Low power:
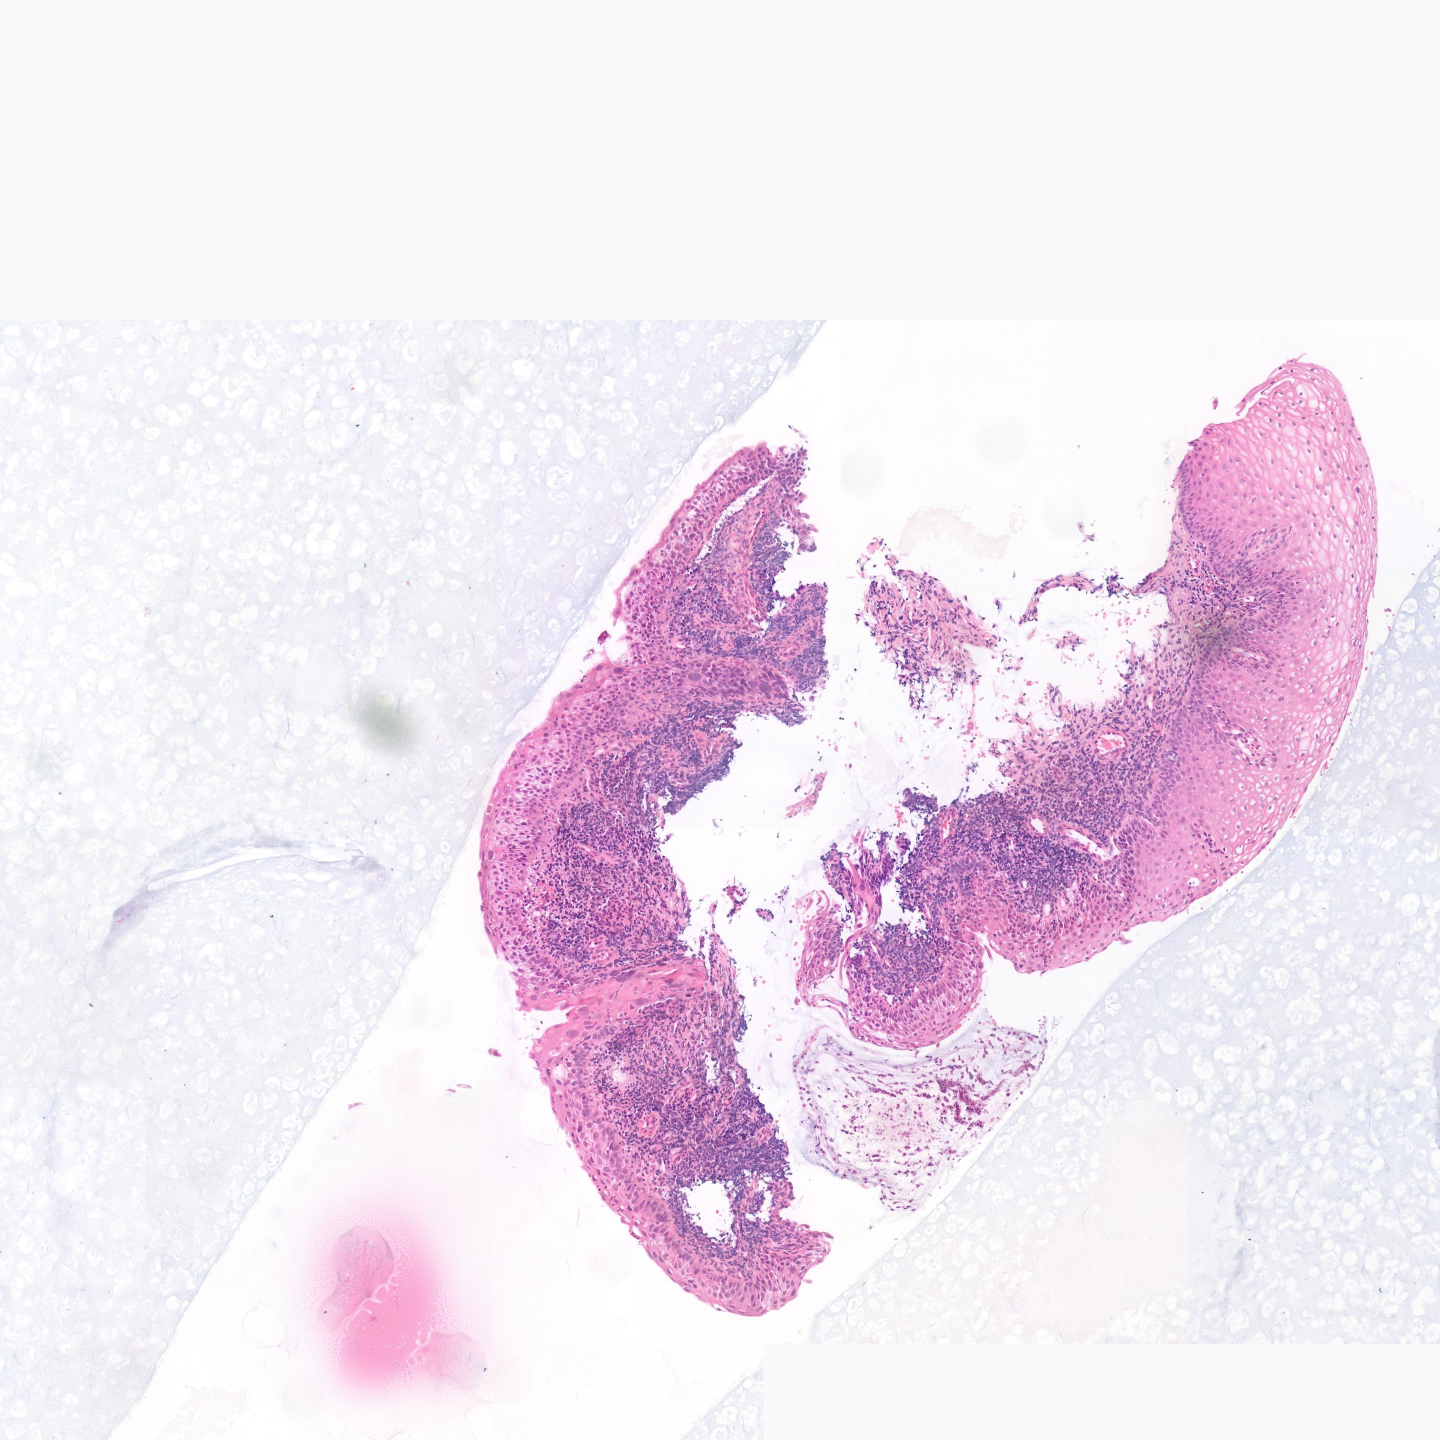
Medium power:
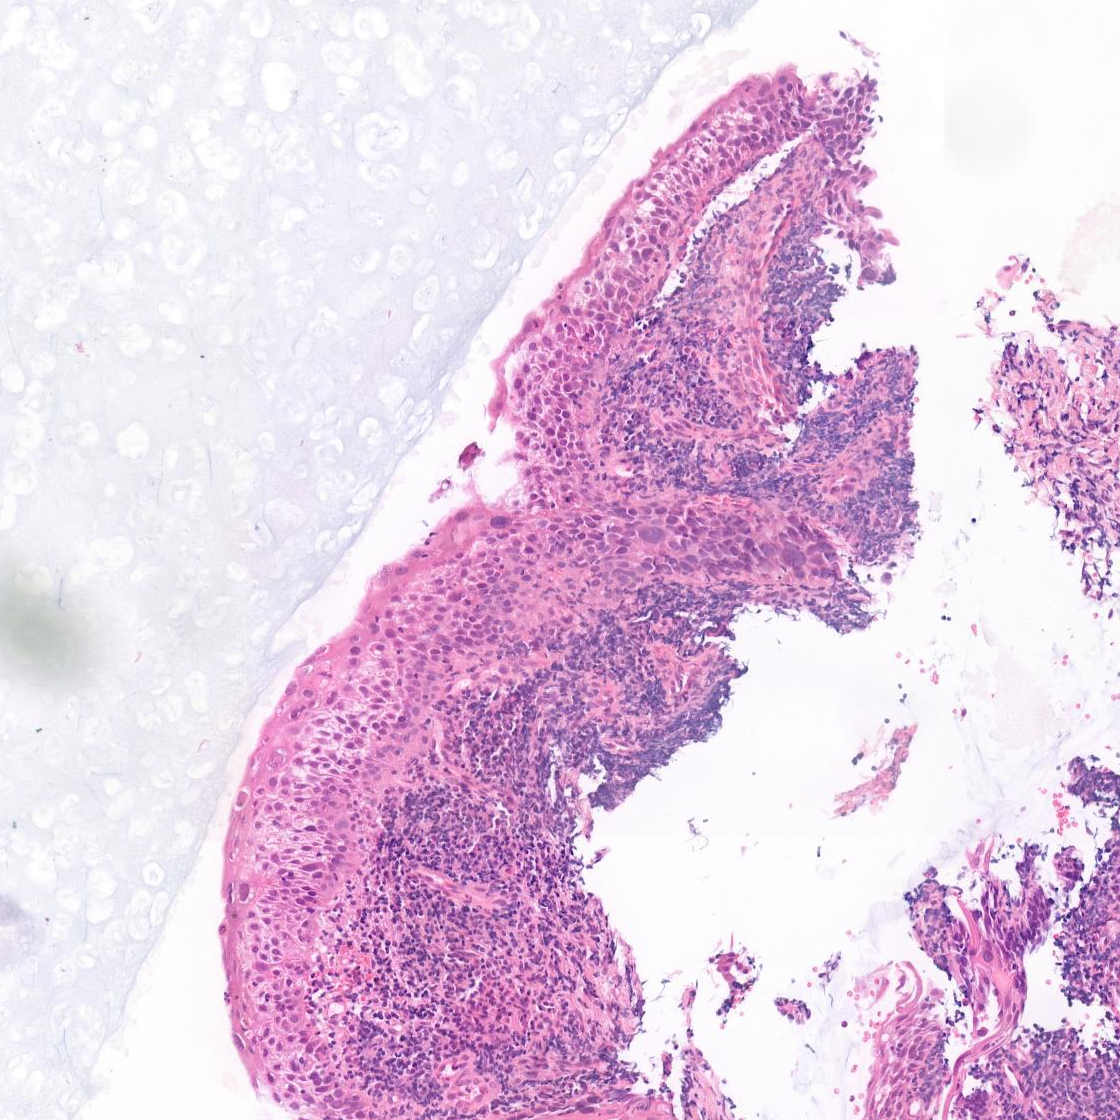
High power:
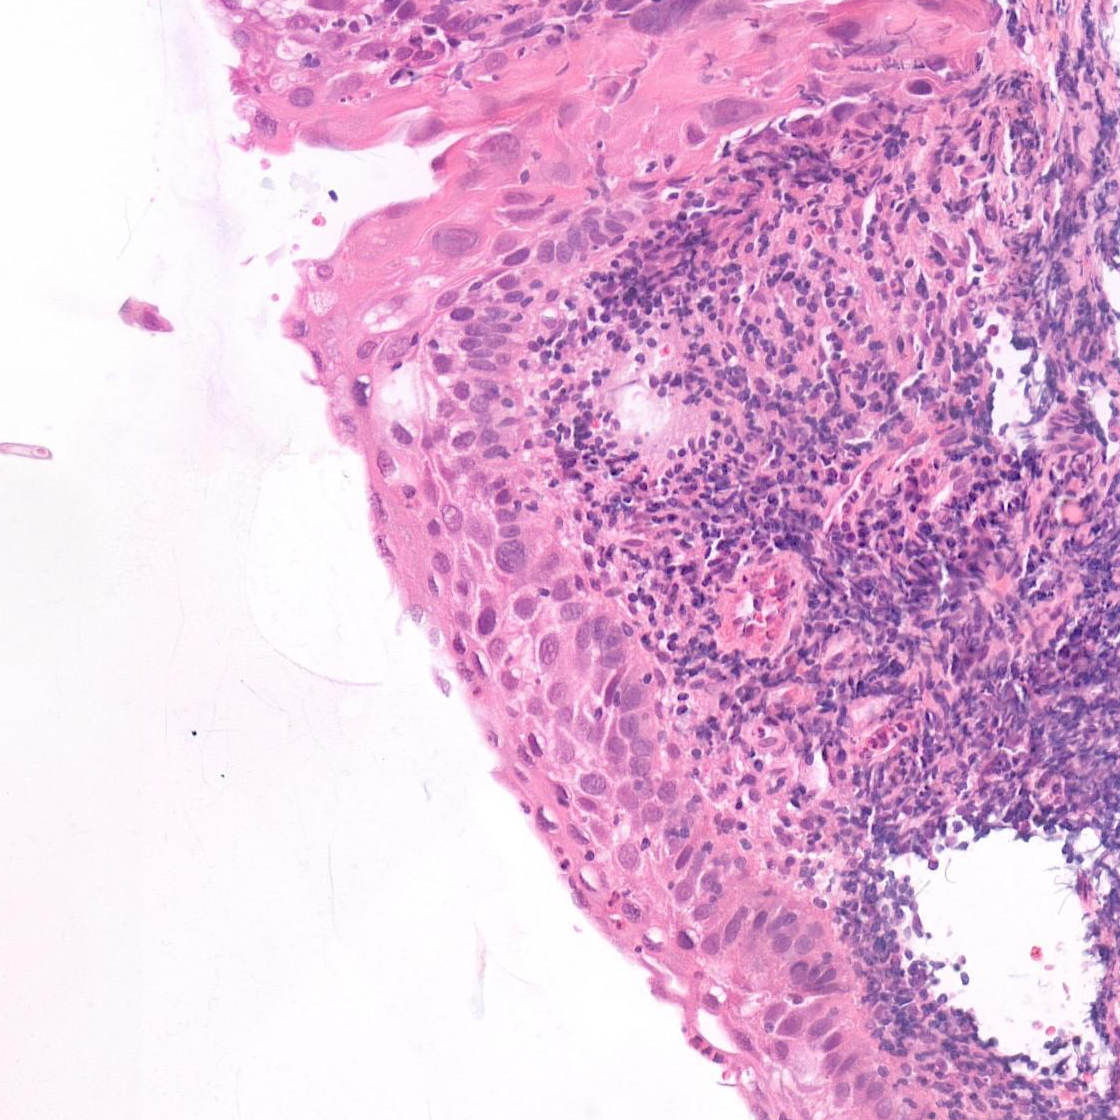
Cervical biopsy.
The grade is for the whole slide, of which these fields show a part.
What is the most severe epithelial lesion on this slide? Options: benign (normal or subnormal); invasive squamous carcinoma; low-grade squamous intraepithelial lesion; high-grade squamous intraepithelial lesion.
Low-grade squamous intraepithelial lesion.